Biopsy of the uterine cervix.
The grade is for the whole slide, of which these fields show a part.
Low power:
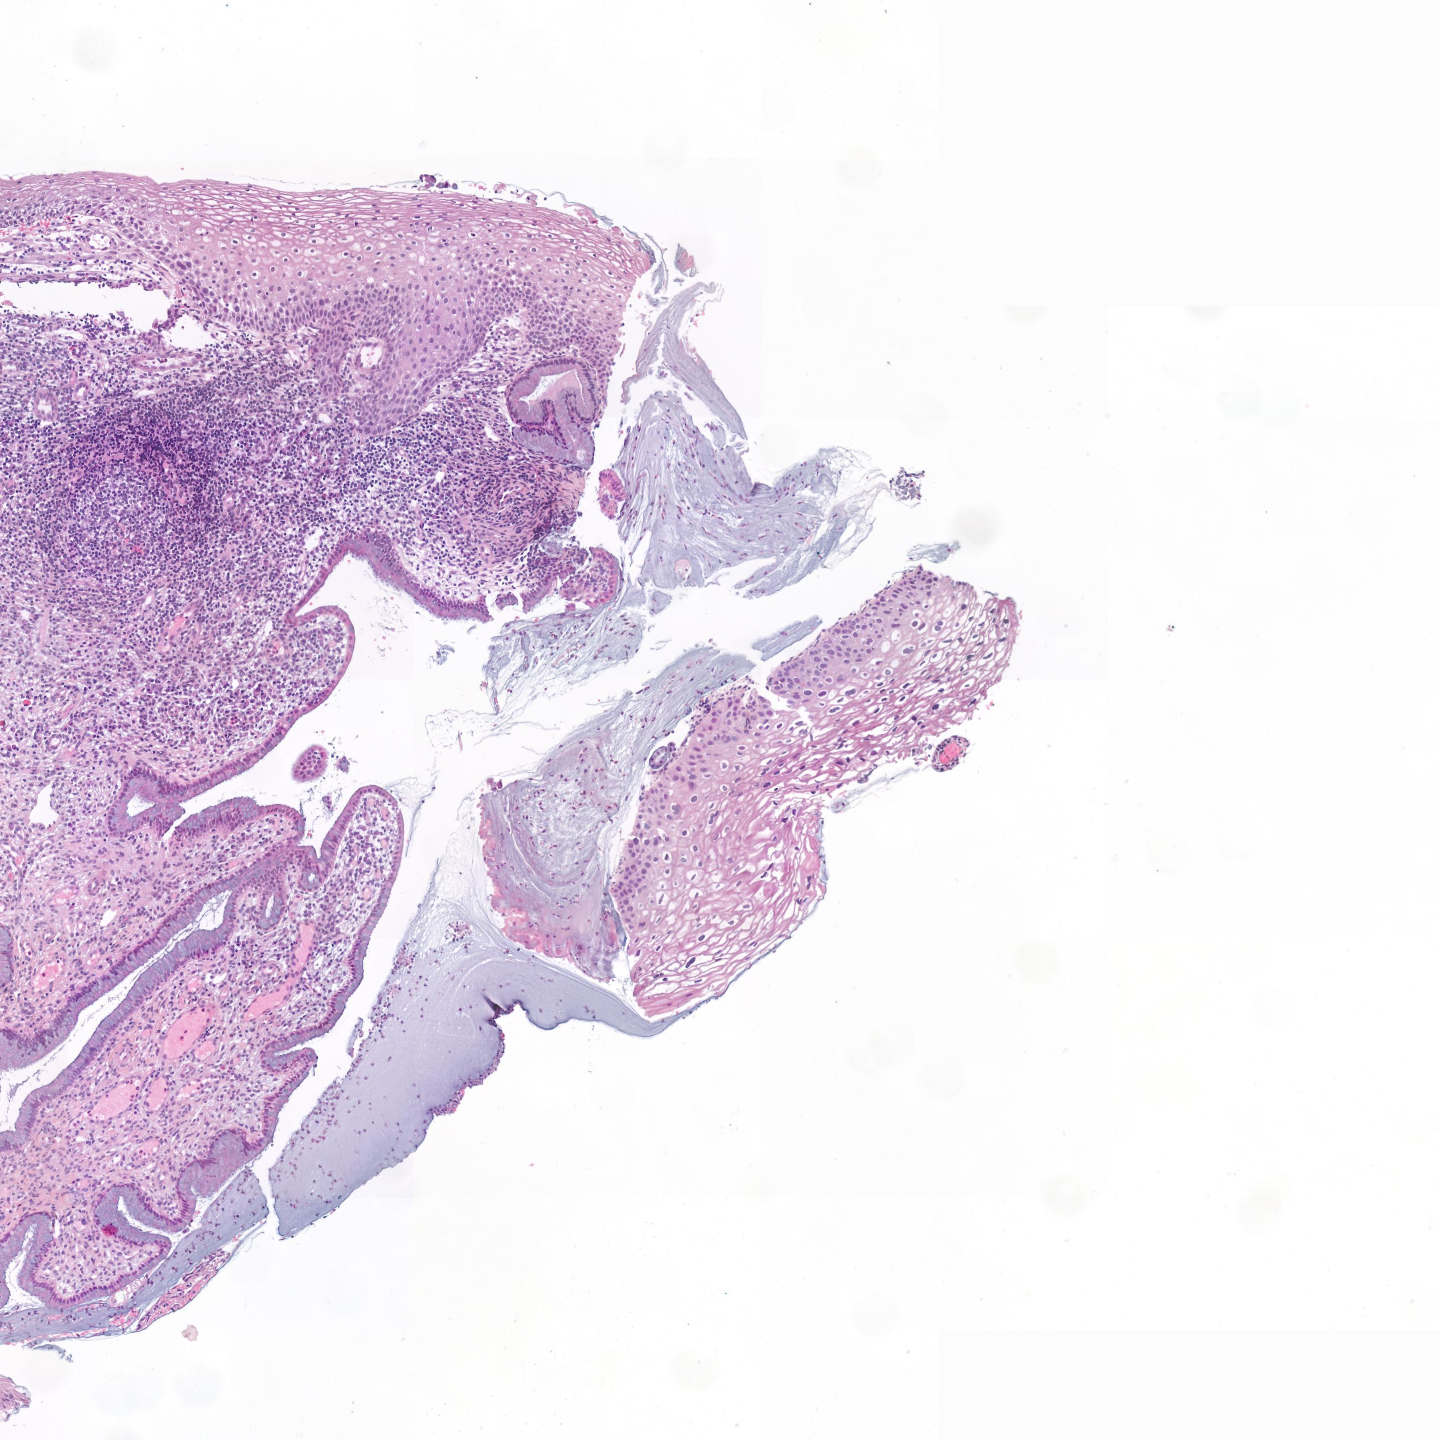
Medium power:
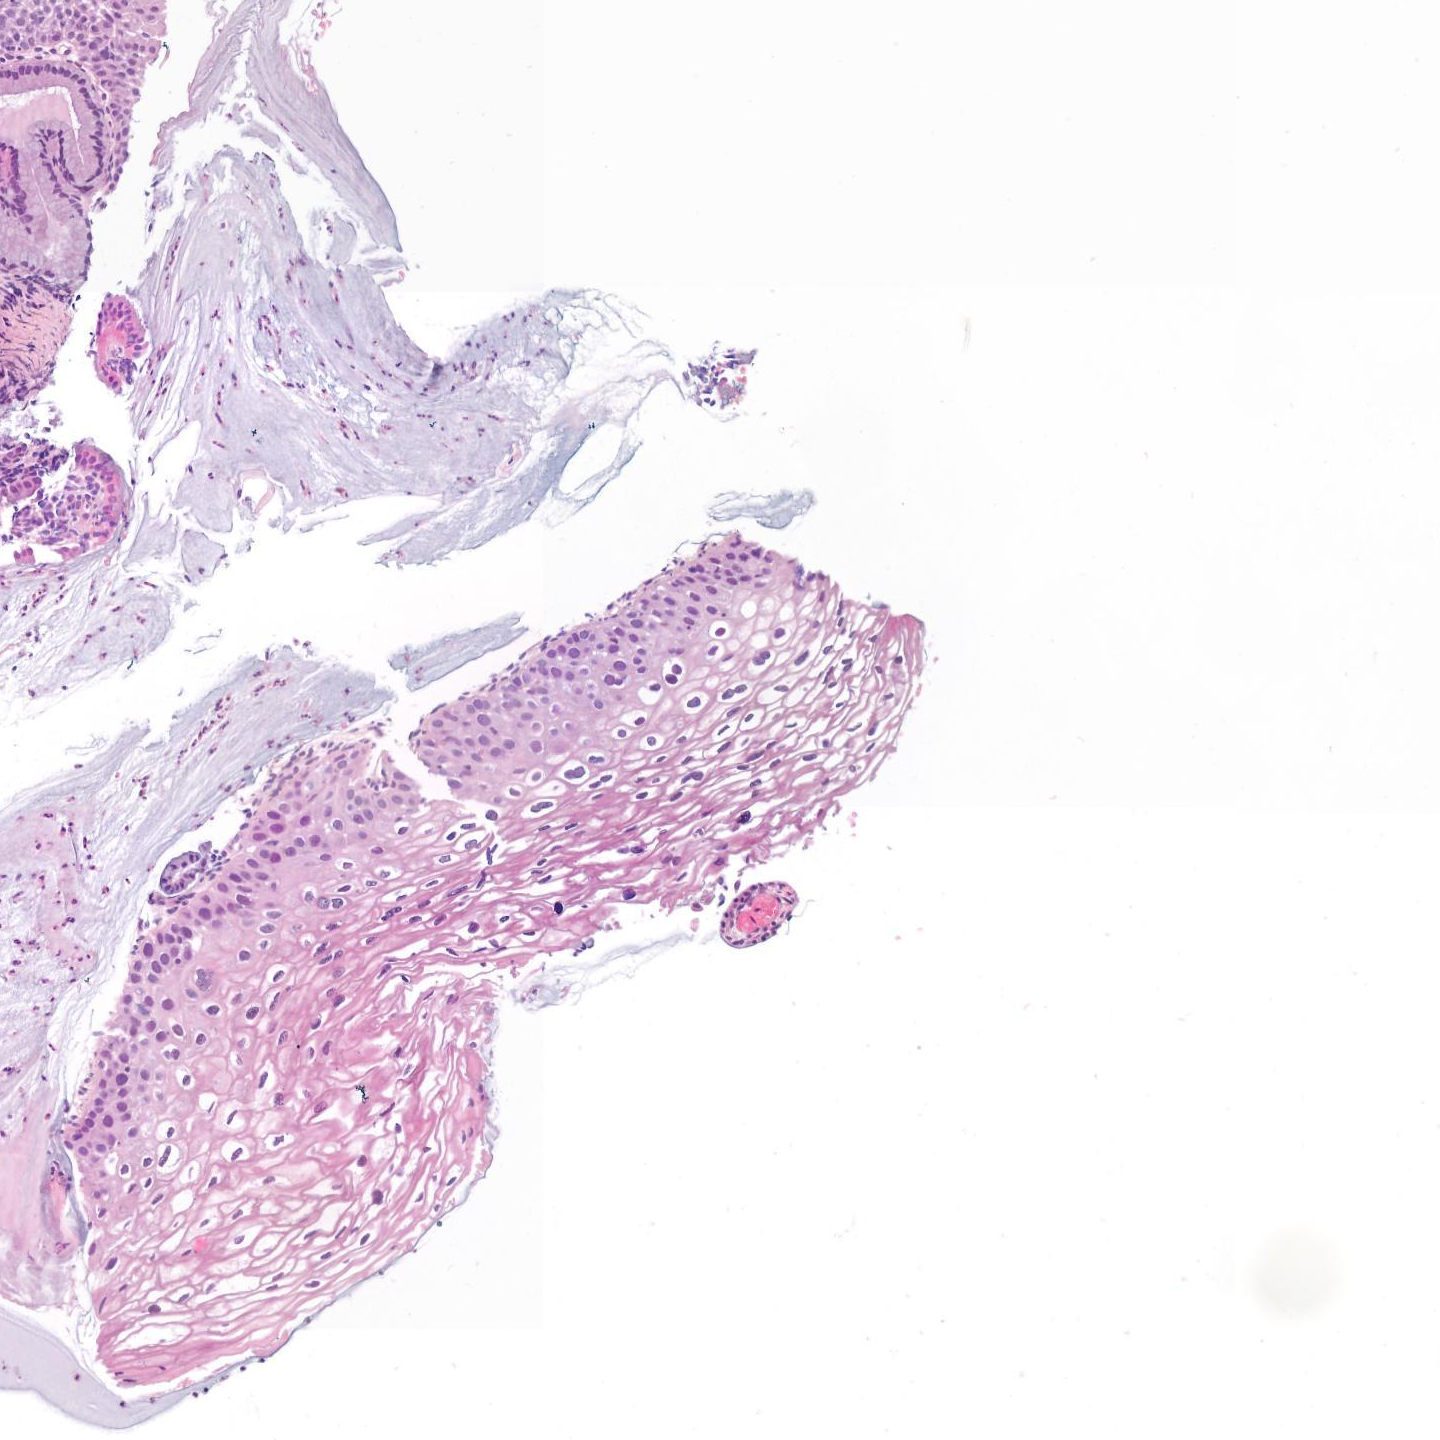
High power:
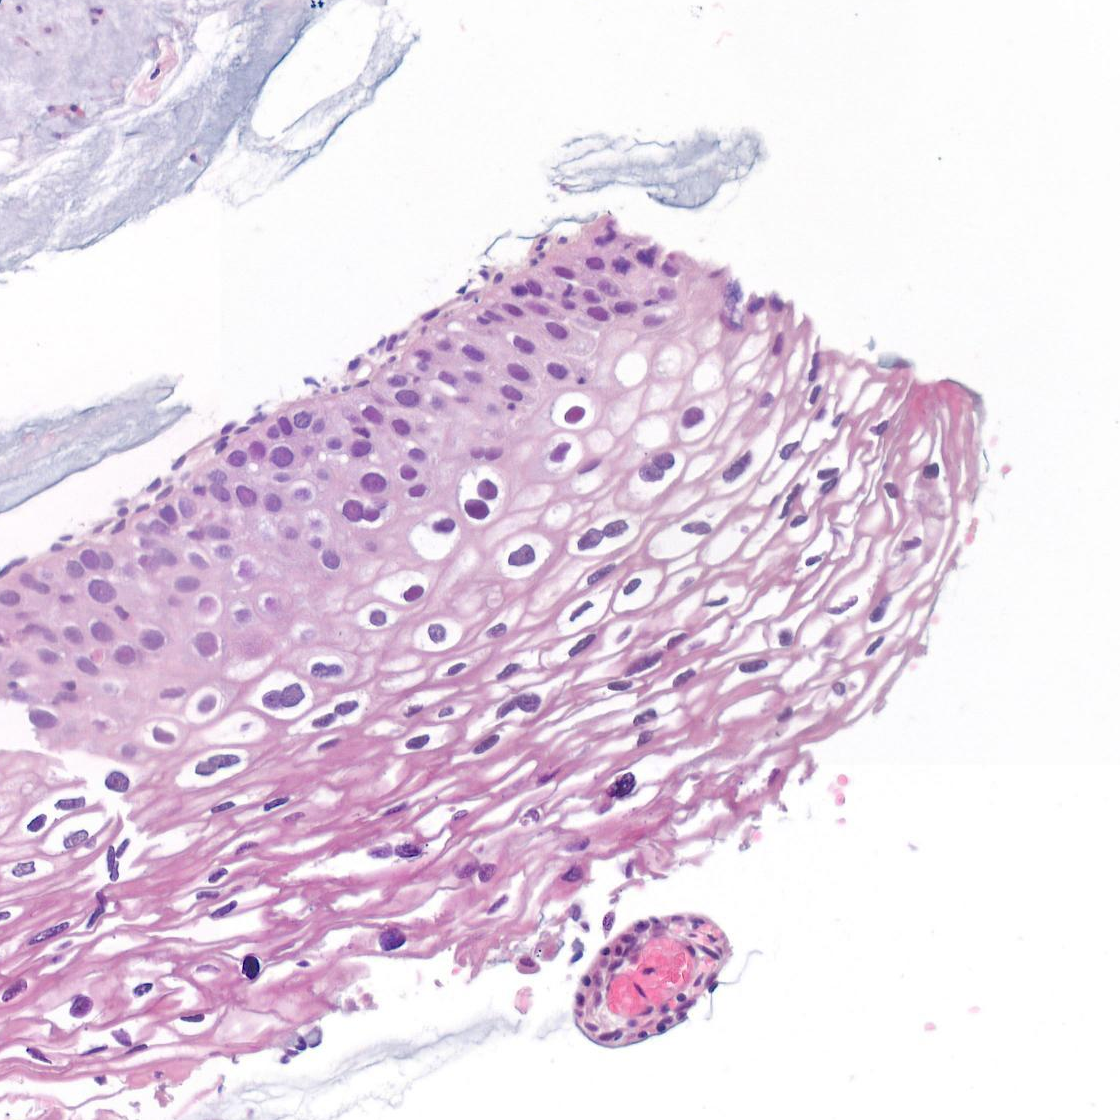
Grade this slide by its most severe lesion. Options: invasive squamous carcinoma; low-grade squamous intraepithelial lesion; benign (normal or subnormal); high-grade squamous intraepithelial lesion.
Low-grade squamous intraepithelial lesion.